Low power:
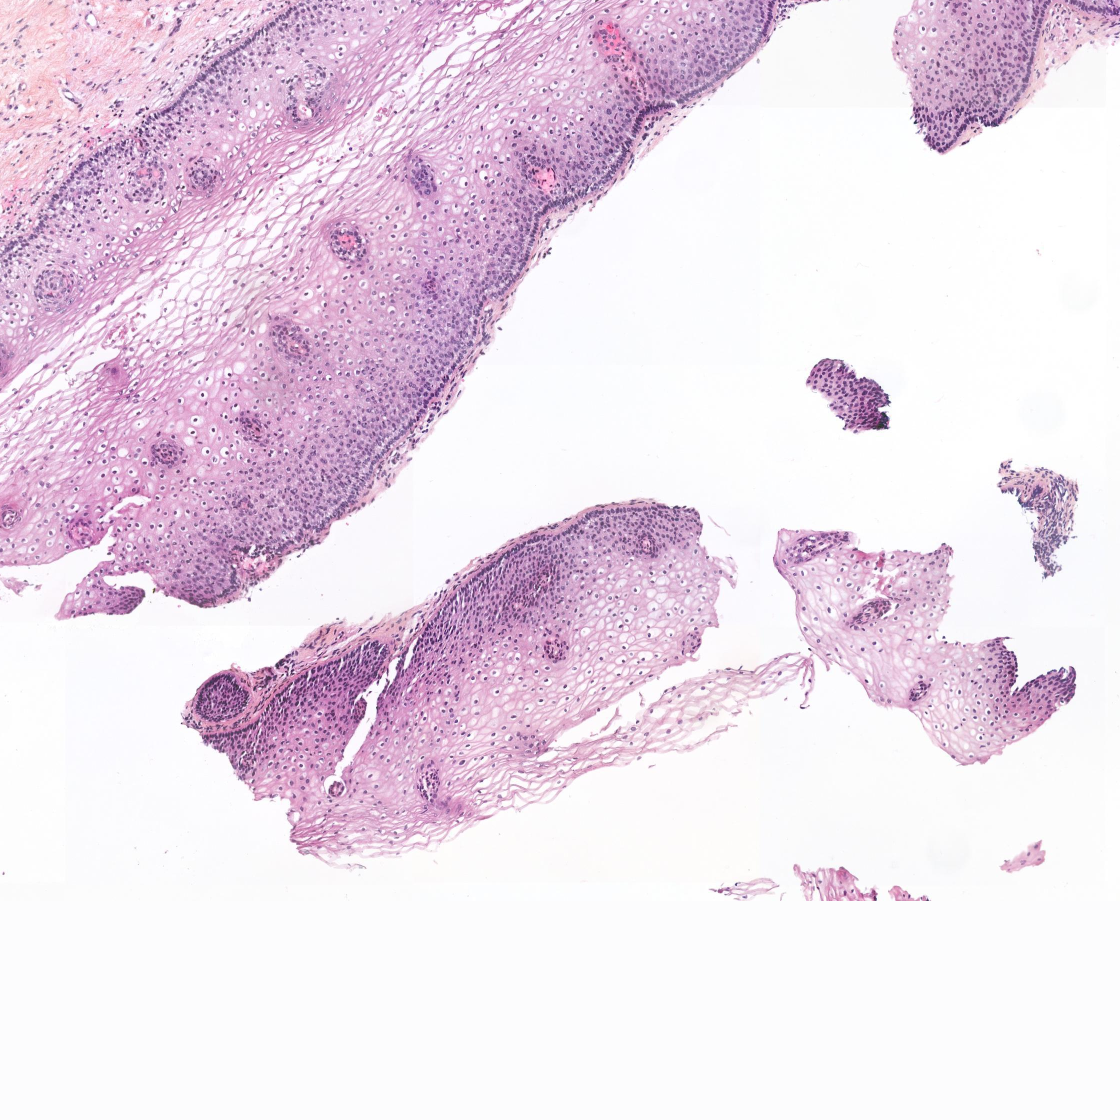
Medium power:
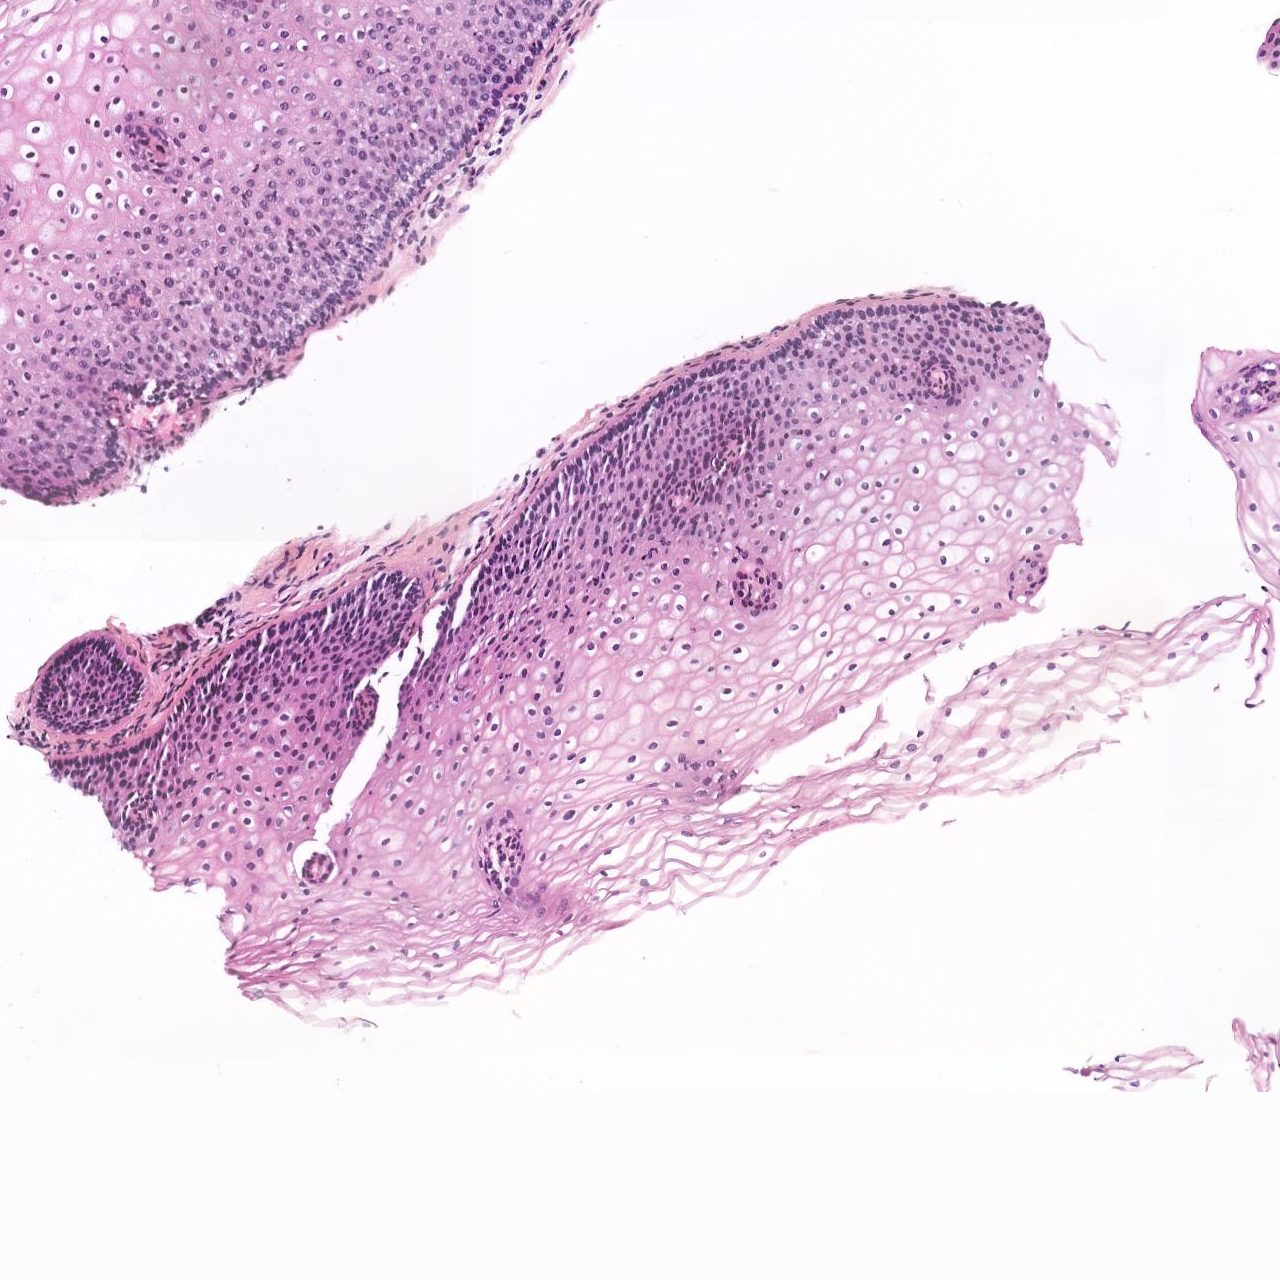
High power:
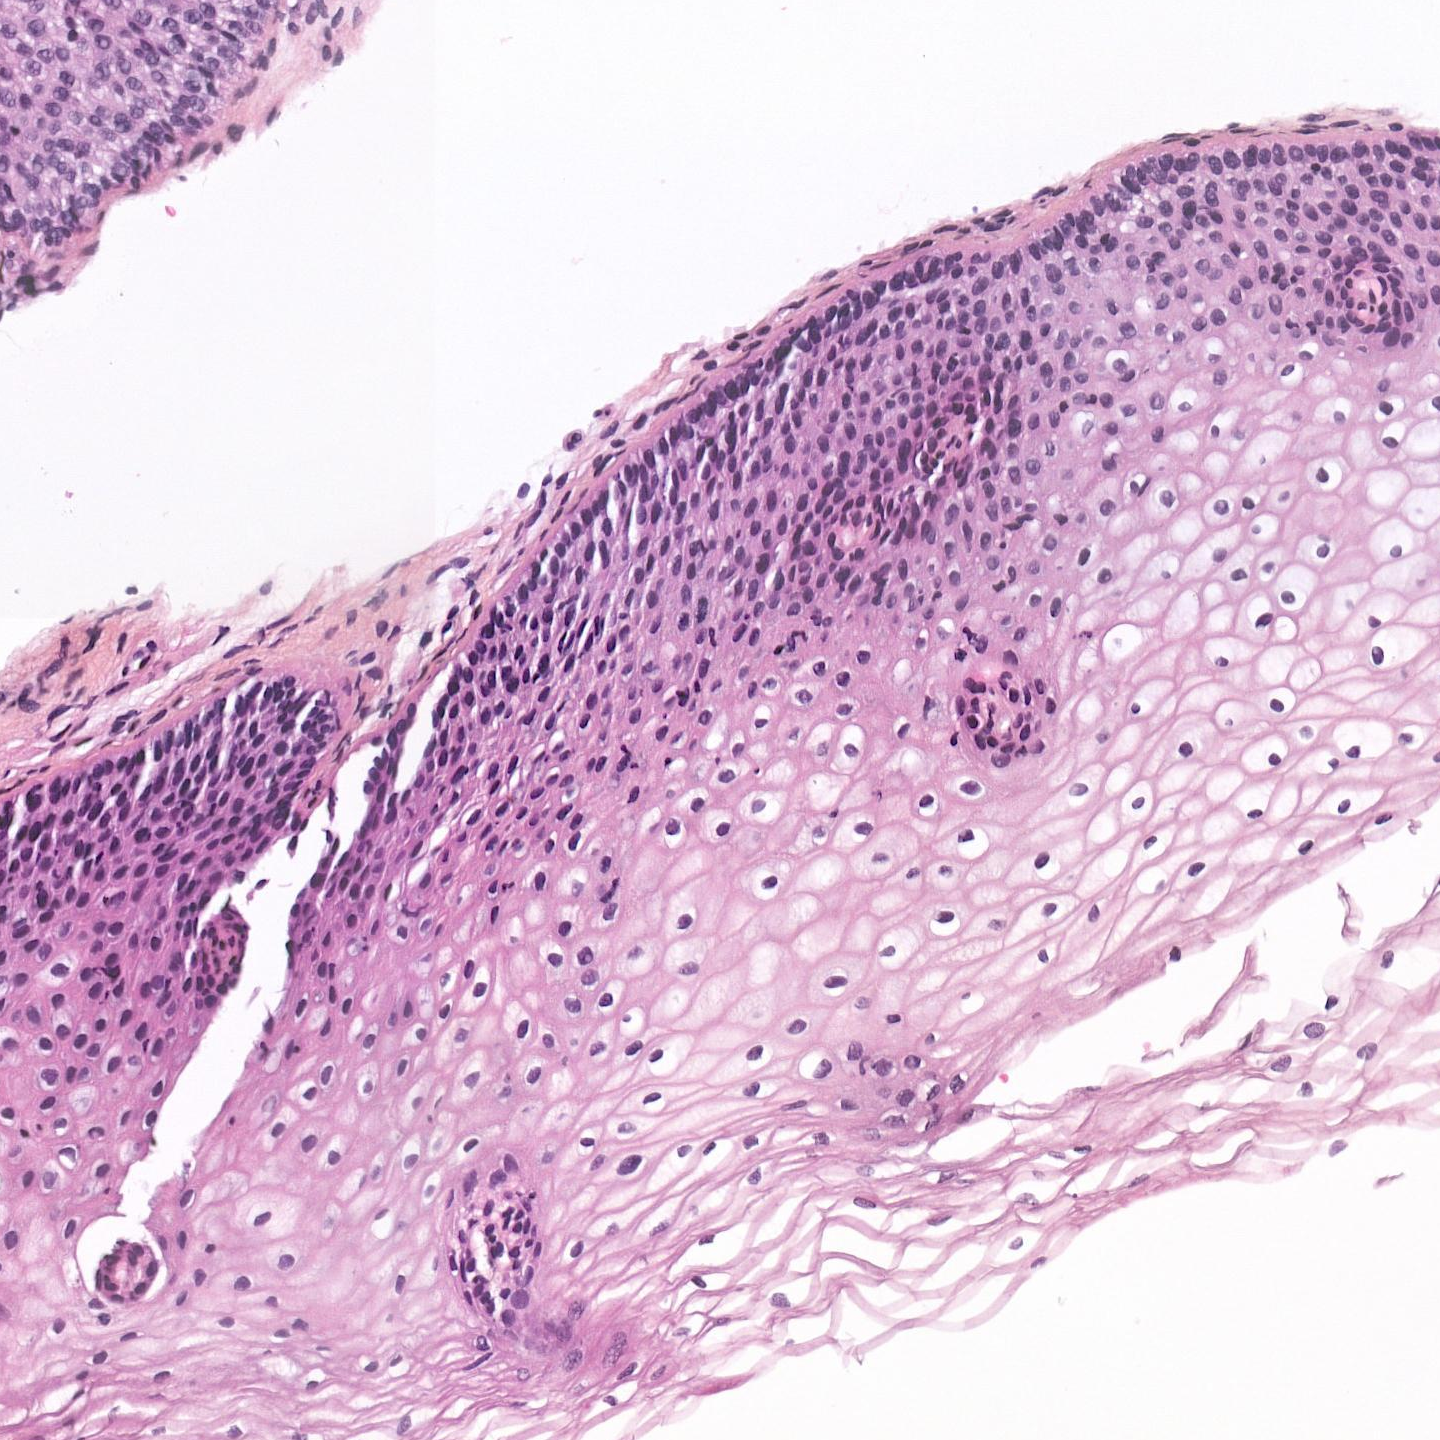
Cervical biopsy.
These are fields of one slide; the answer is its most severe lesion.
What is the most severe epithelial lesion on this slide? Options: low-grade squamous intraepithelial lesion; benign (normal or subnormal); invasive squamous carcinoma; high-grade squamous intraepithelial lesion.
Benign (normal or subnormal).